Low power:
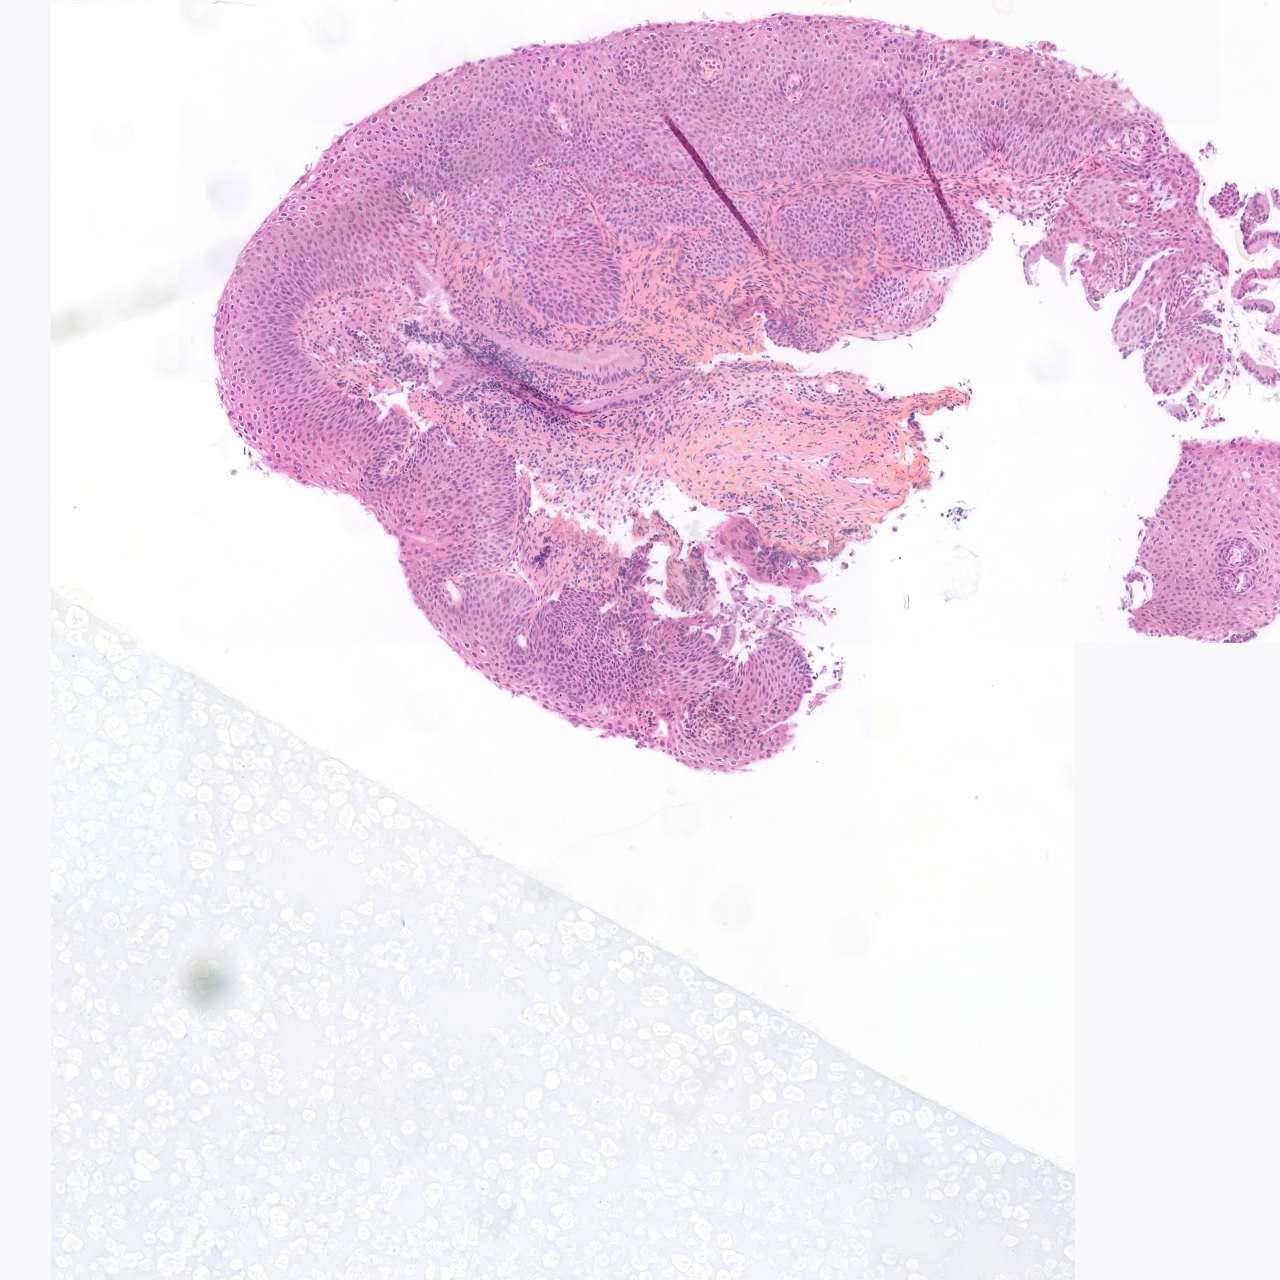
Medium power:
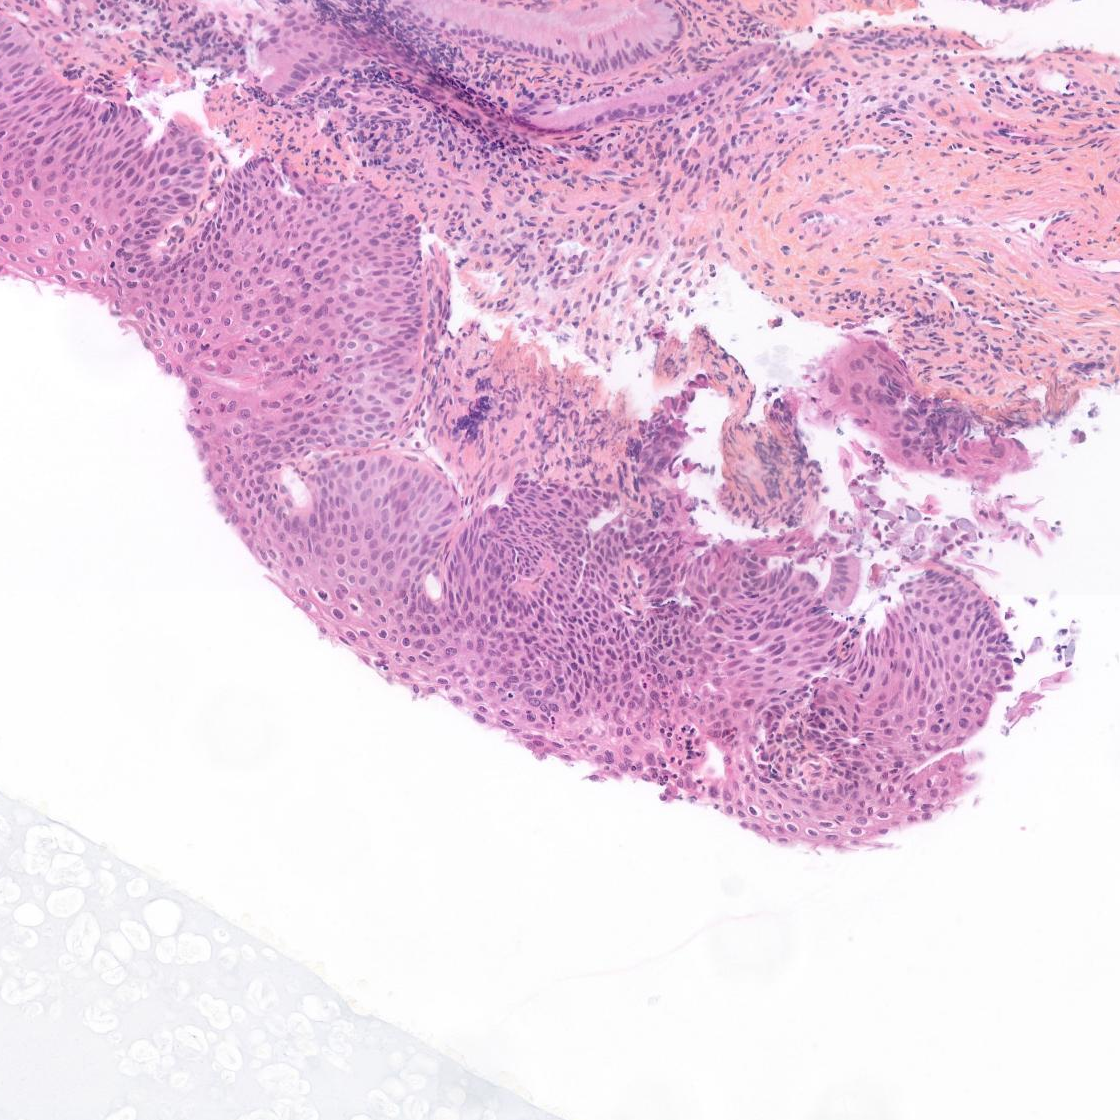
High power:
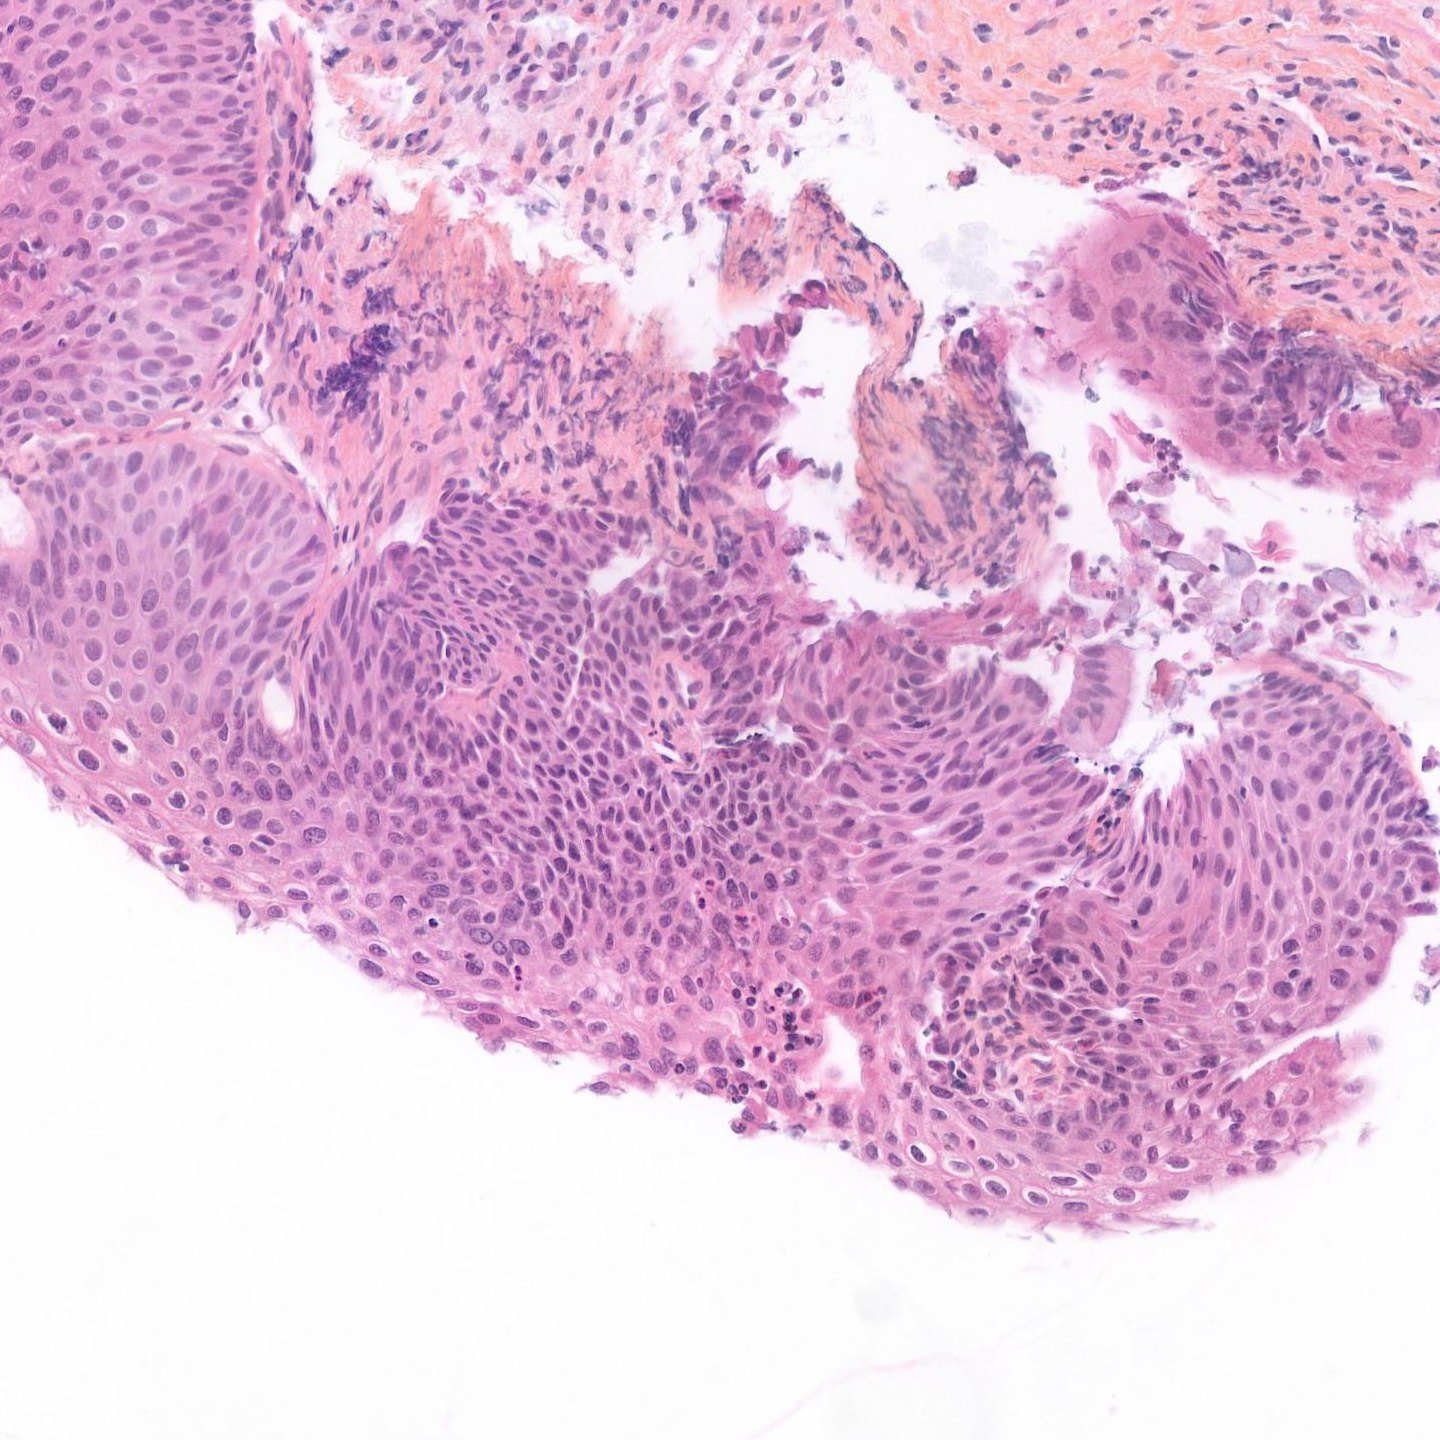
Biopsy of the uterine cervix.
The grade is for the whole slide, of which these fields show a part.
High-grade squamous intraepithelial lesion.